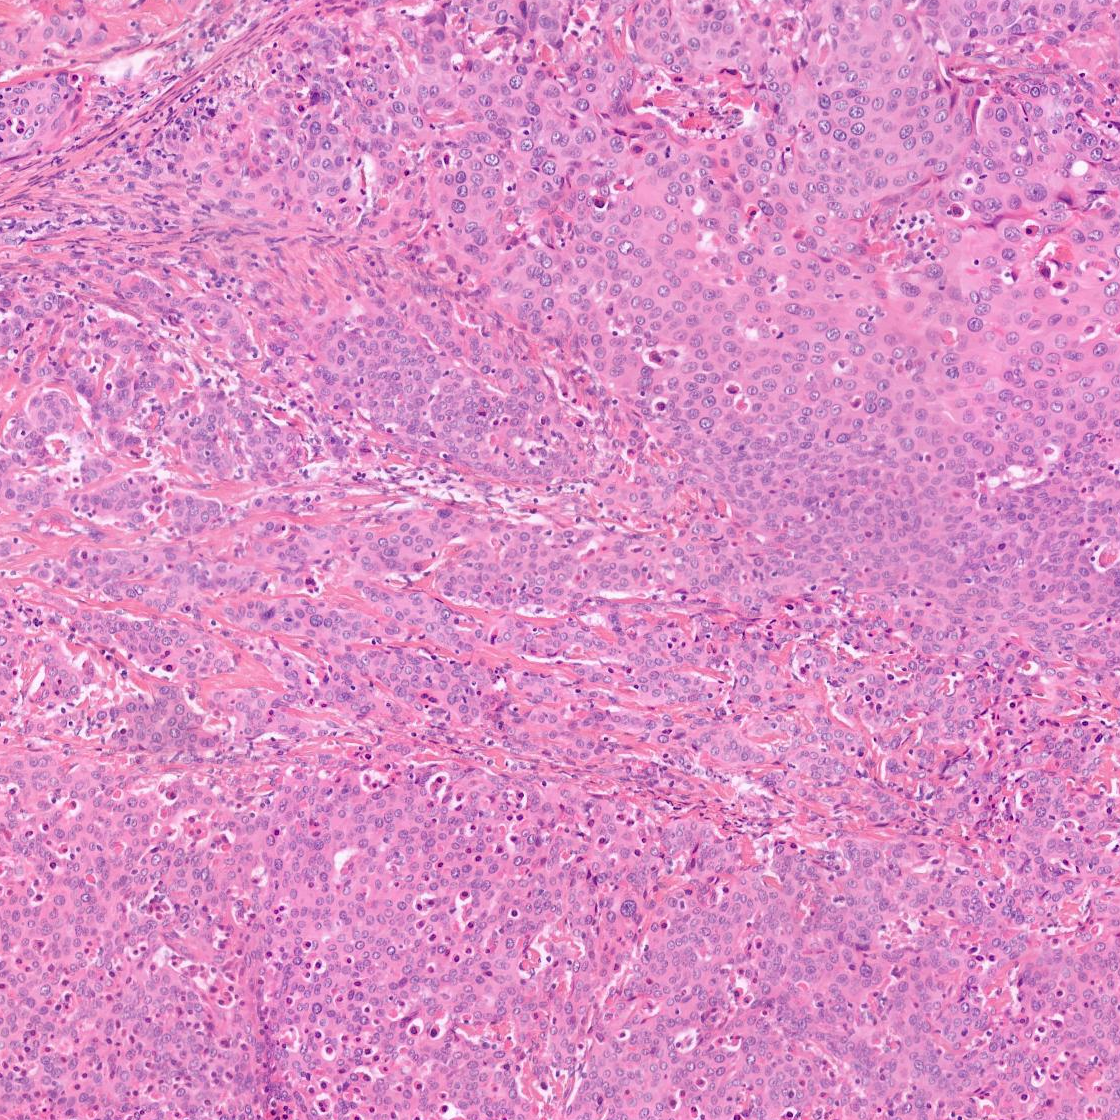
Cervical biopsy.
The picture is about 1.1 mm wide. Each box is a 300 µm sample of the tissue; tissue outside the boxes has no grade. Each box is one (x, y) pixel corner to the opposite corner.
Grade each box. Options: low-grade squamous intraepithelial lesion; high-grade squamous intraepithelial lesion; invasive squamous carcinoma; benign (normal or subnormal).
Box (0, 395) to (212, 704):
Invasive squamous carcinoma.
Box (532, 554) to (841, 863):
Invasive squamous carcinoma.